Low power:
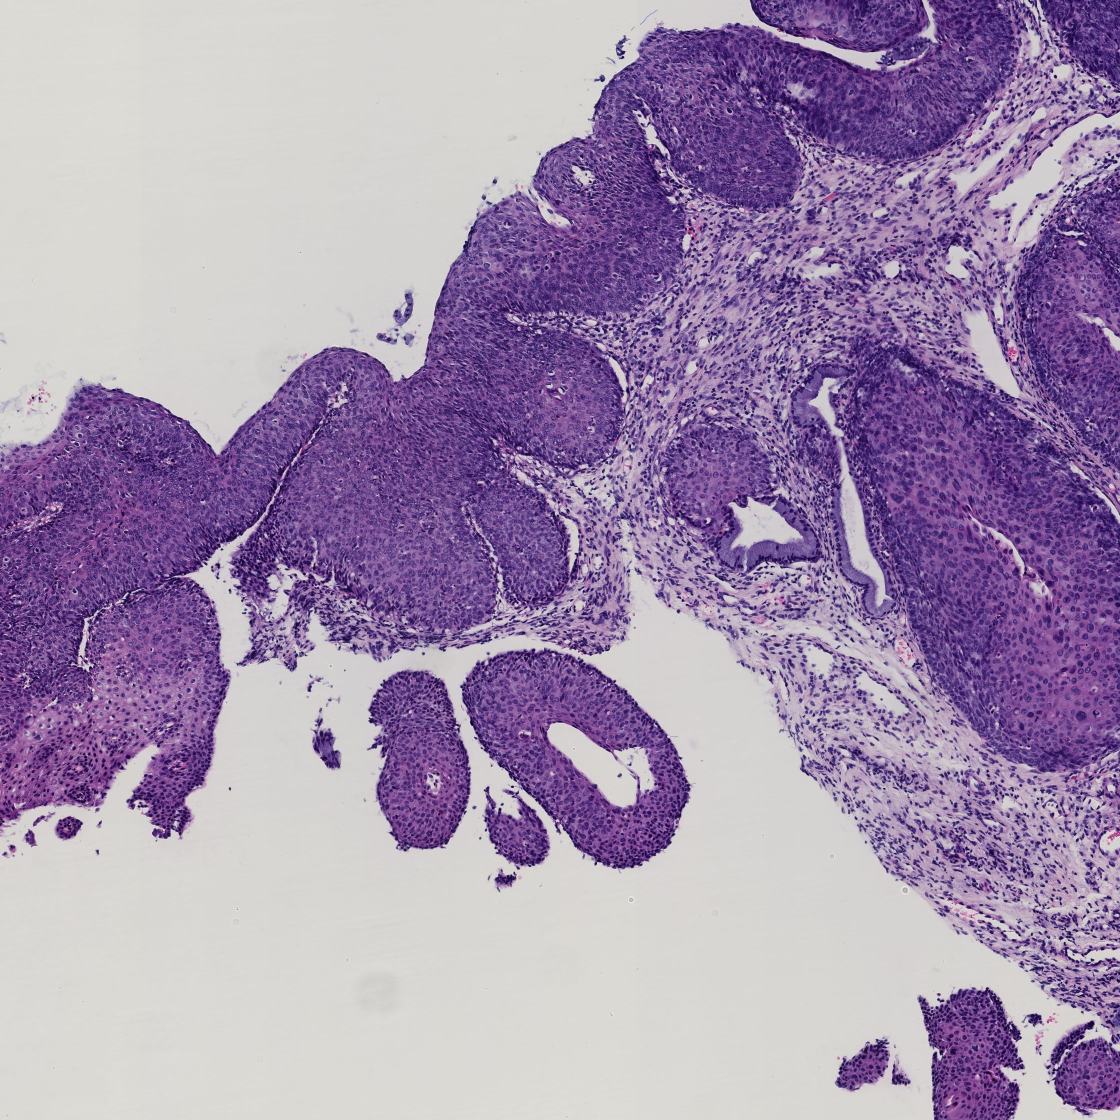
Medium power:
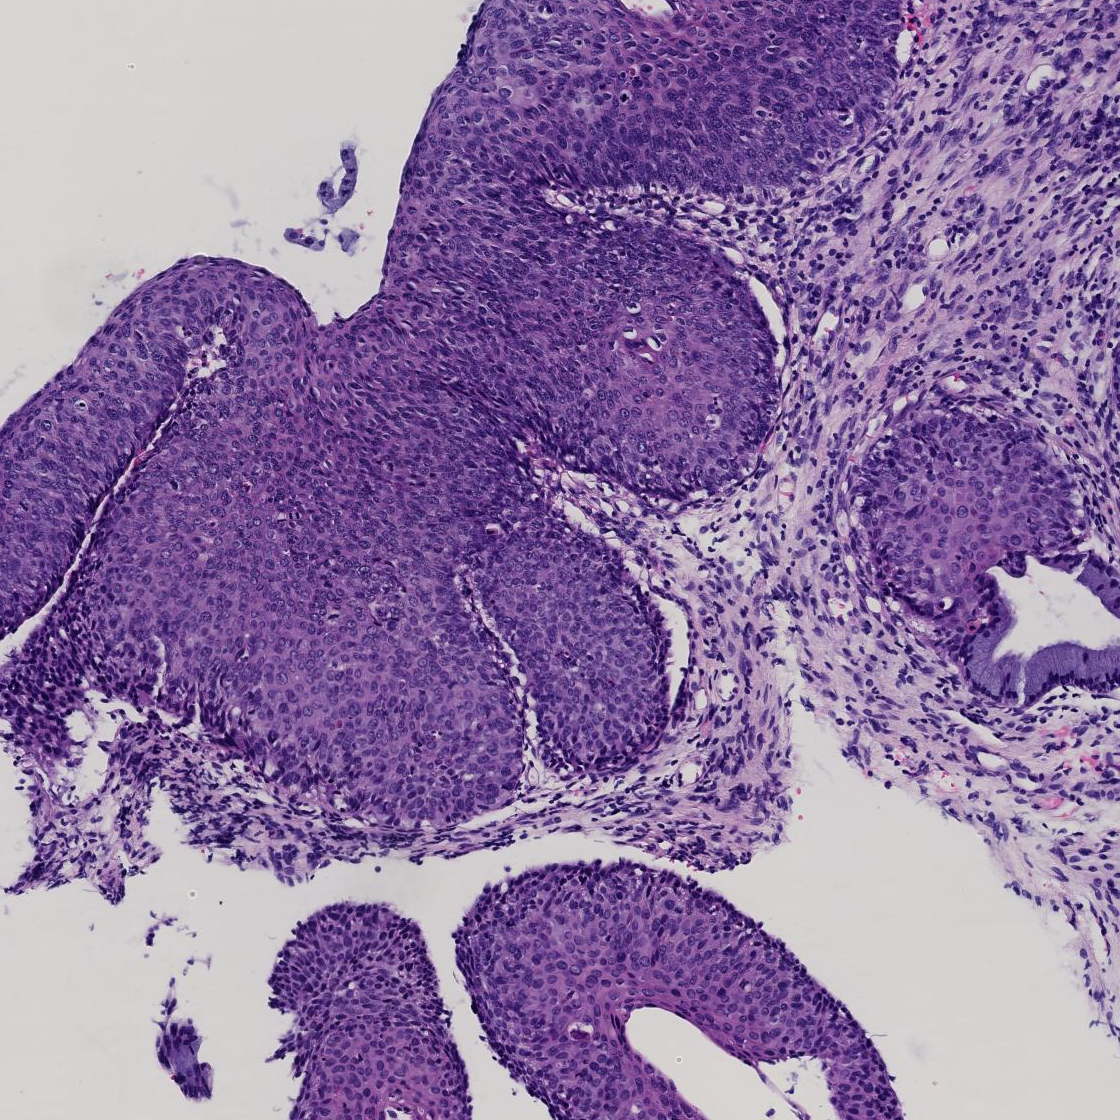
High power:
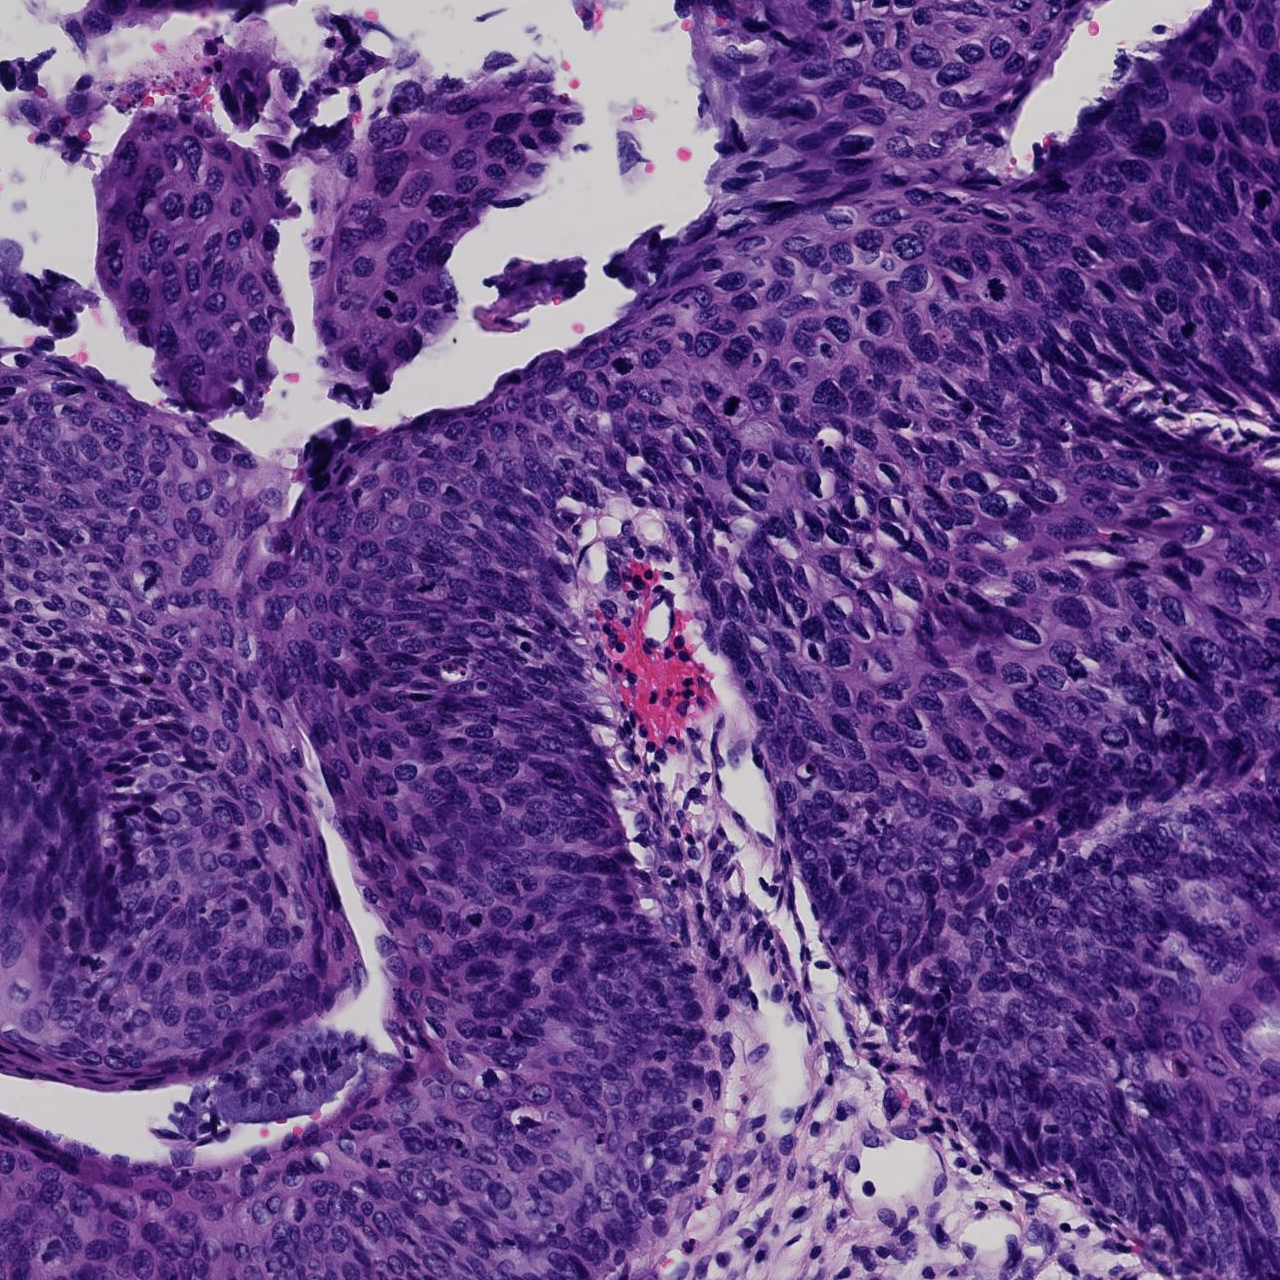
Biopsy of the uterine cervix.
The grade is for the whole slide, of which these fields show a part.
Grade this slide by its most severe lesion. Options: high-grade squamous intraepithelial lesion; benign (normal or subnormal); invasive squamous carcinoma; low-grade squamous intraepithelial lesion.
High-grade squamous intraepithelial lesion.